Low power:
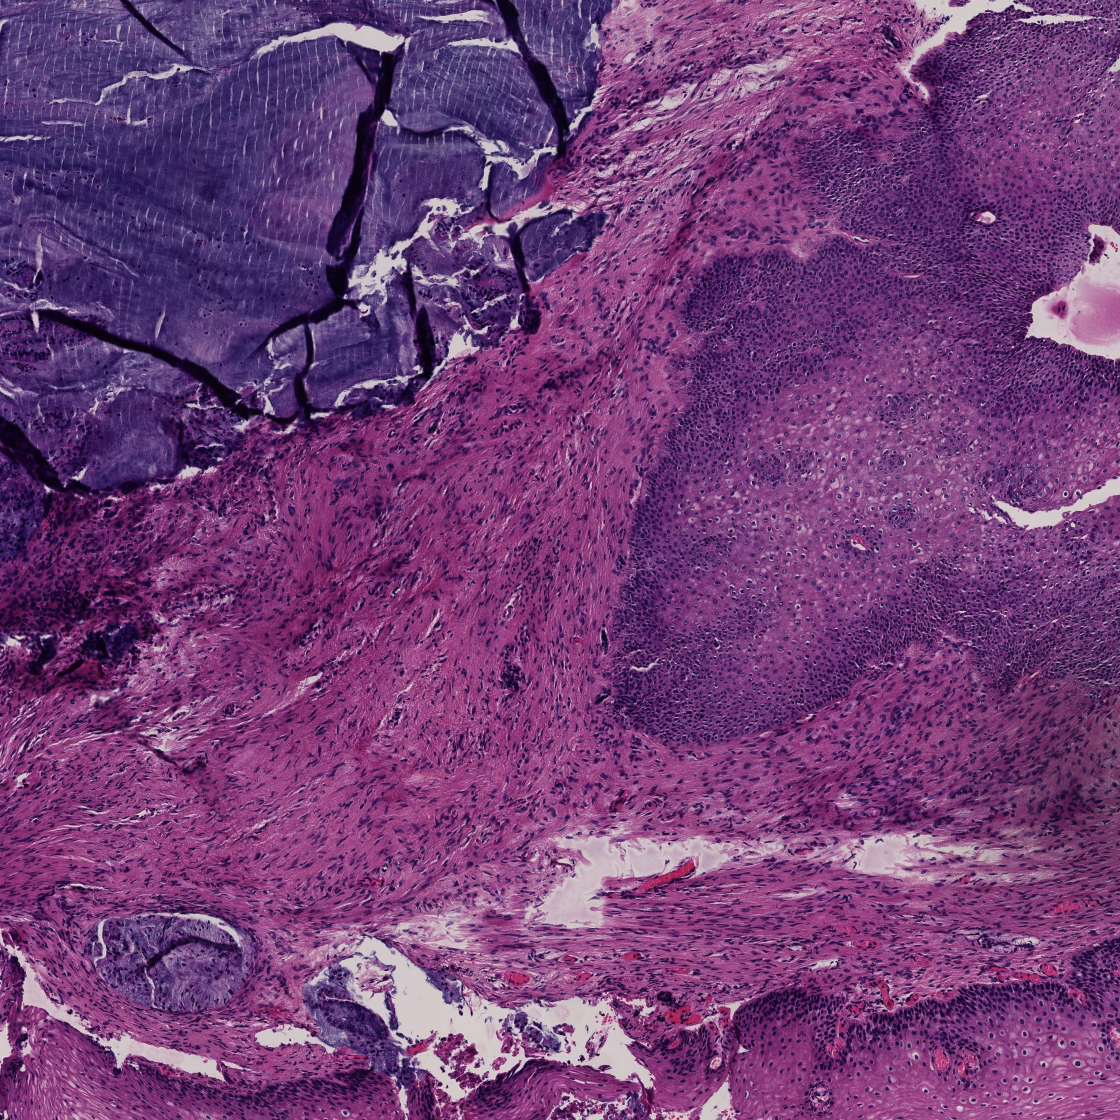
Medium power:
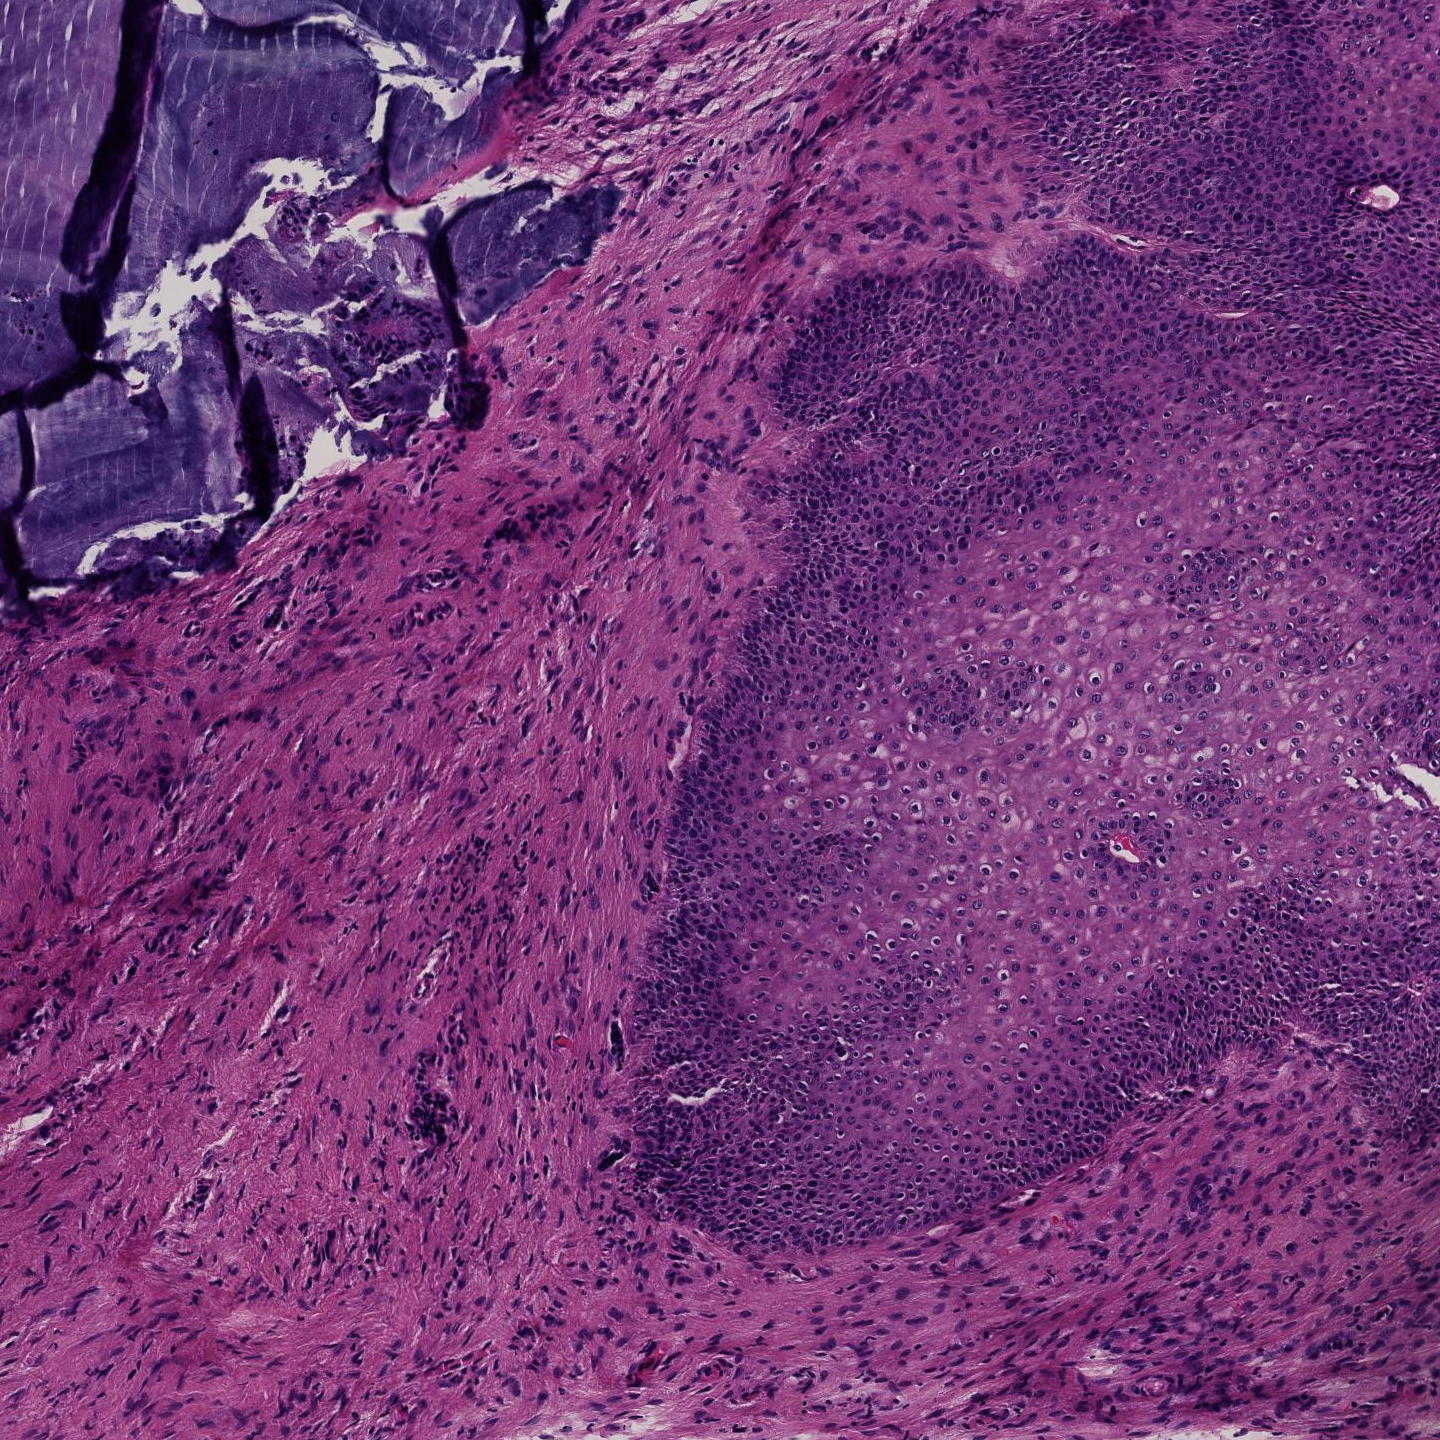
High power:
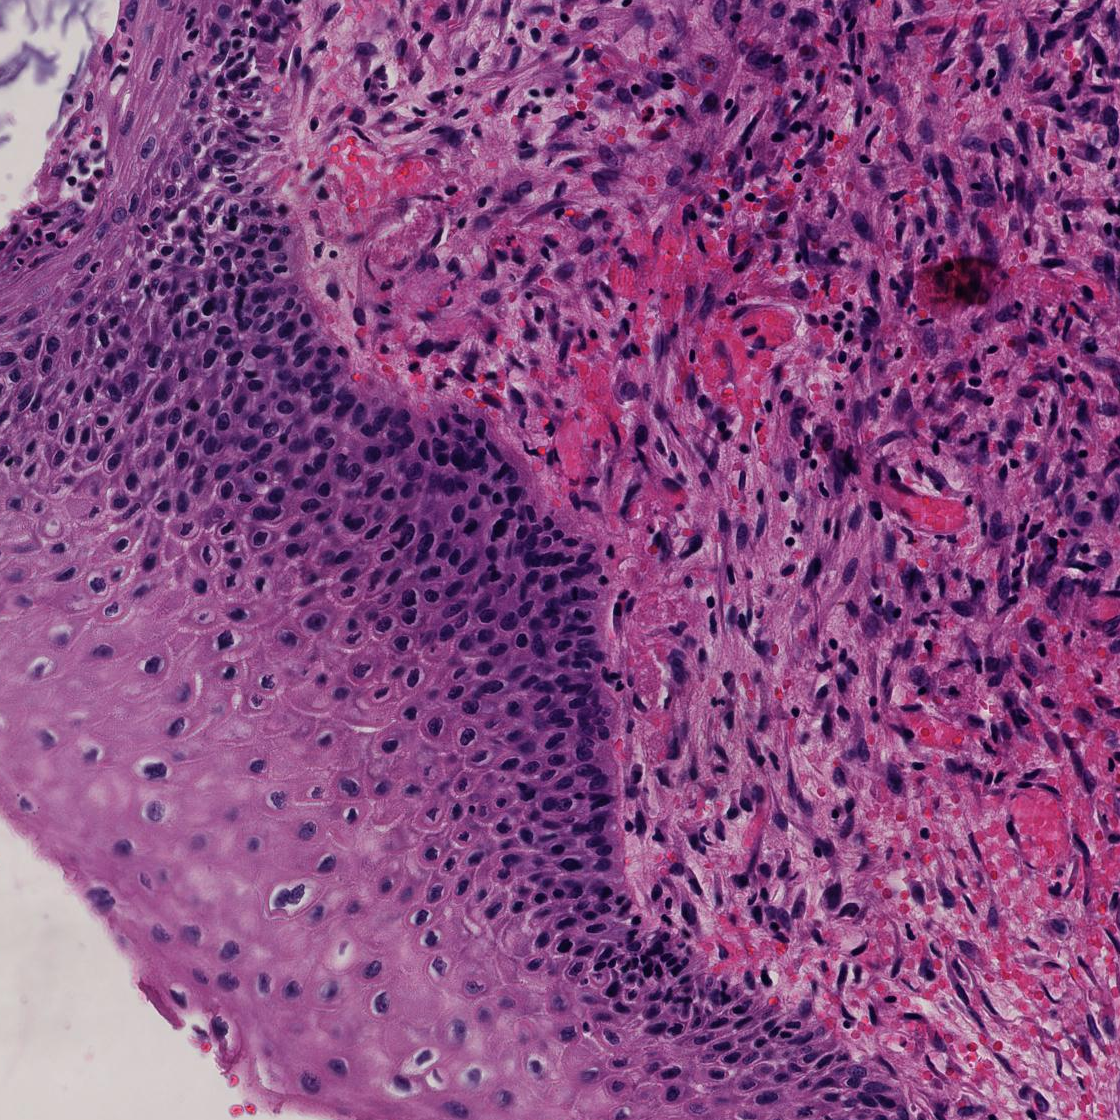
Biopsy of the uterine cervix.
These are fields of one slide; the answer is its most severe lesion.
Most severe finding on the slide: low-grade squamous intraepithelial lesion.